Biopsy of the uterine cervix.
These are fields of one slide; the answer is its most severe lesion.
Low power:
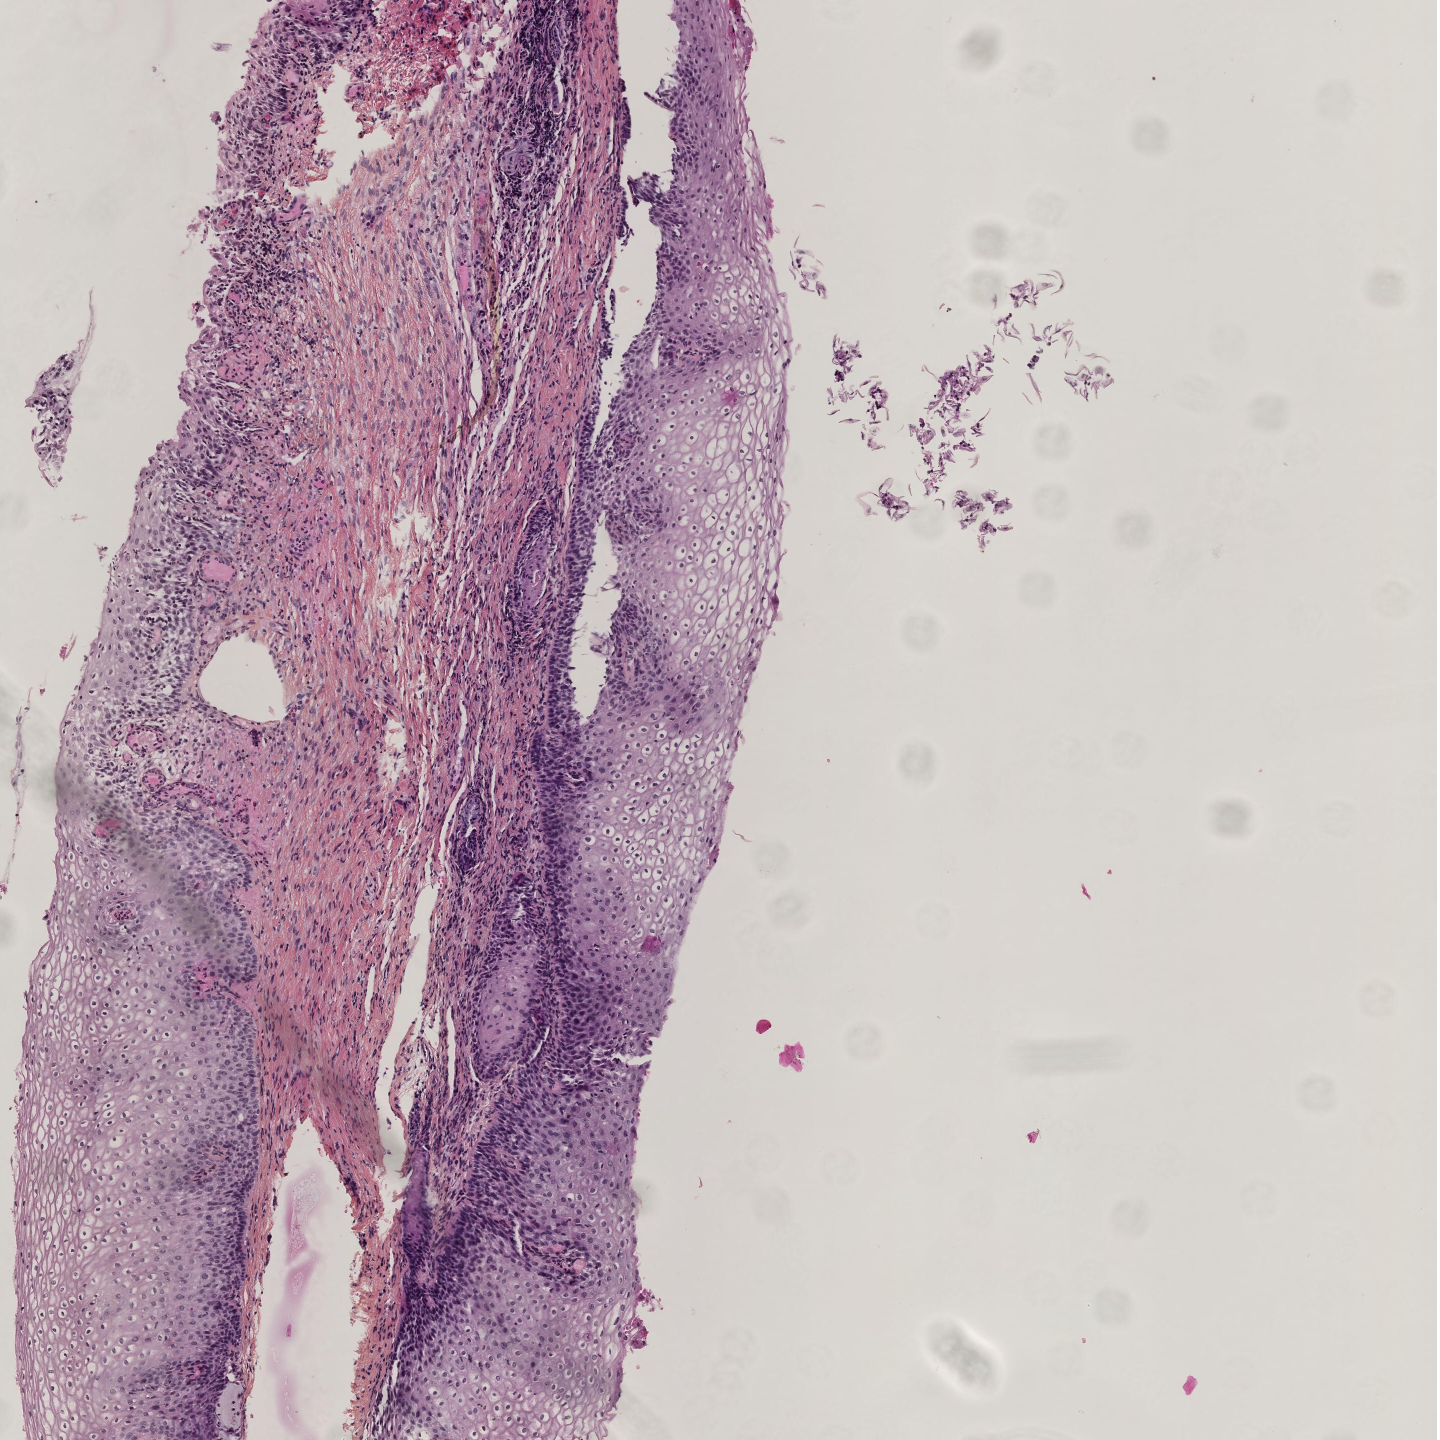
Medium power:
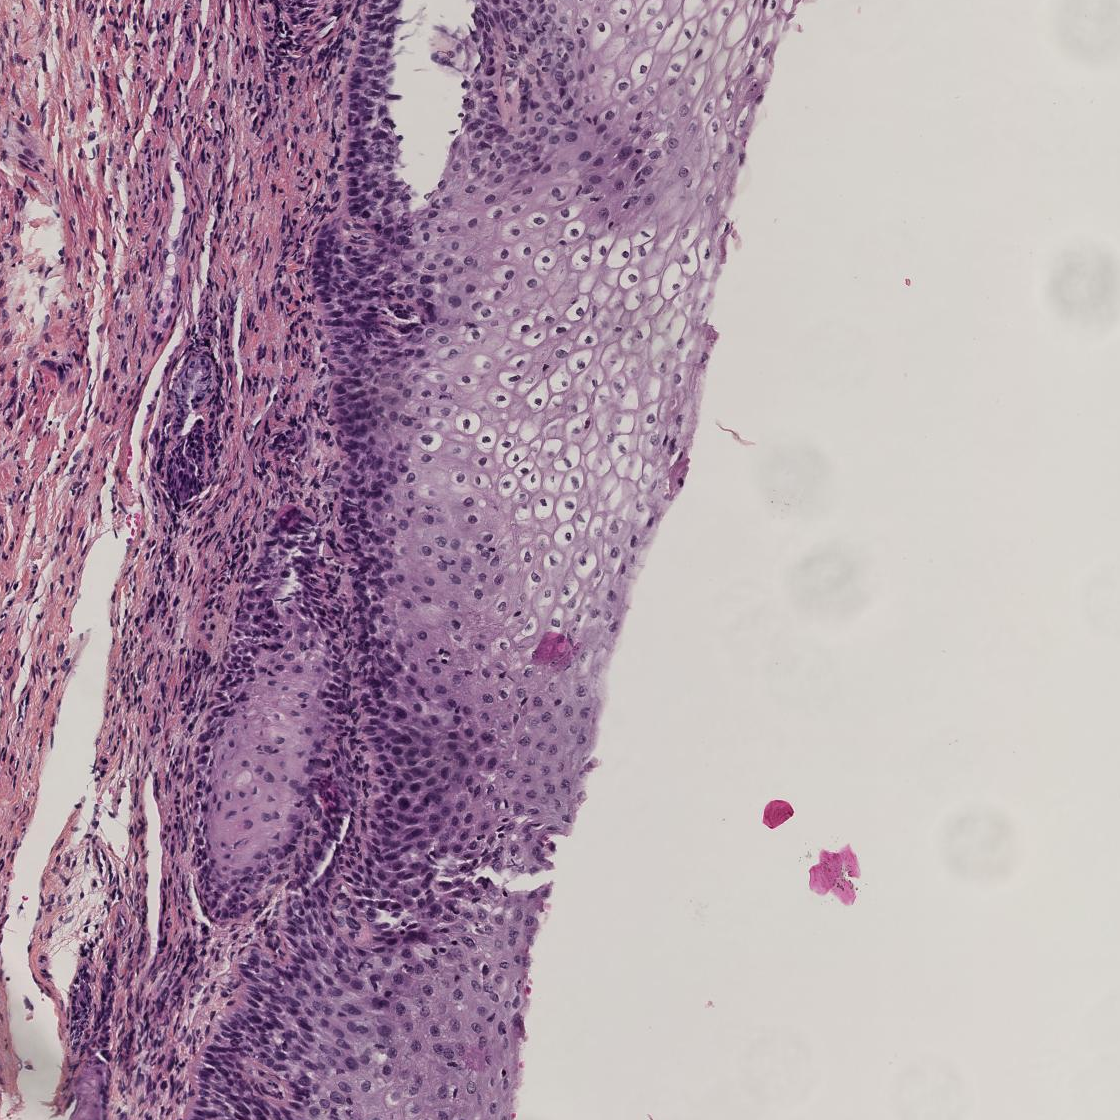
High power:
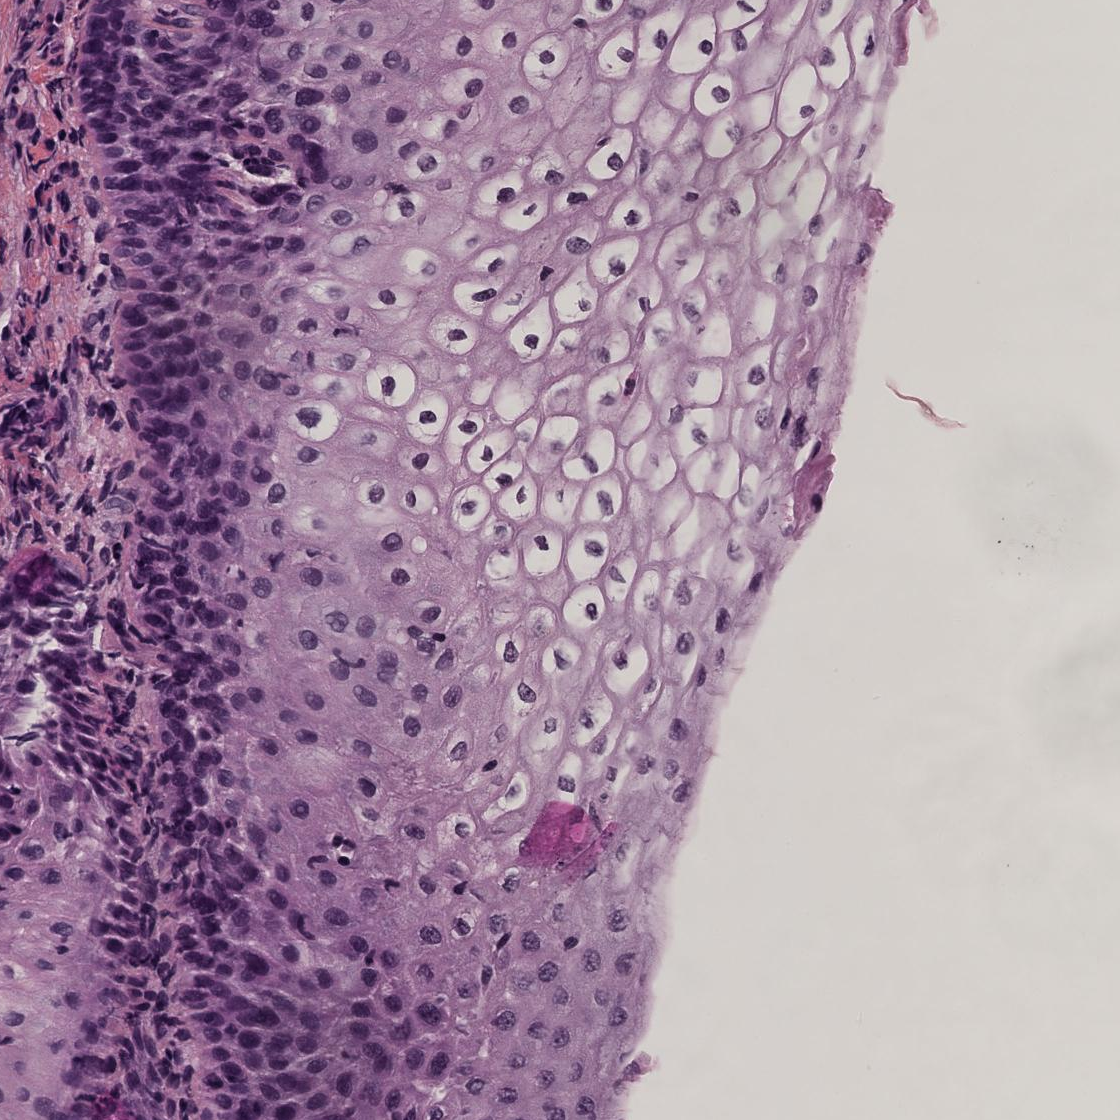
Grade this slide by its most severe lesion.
Slide grade: low-grade squamous intraepithelial lesion.